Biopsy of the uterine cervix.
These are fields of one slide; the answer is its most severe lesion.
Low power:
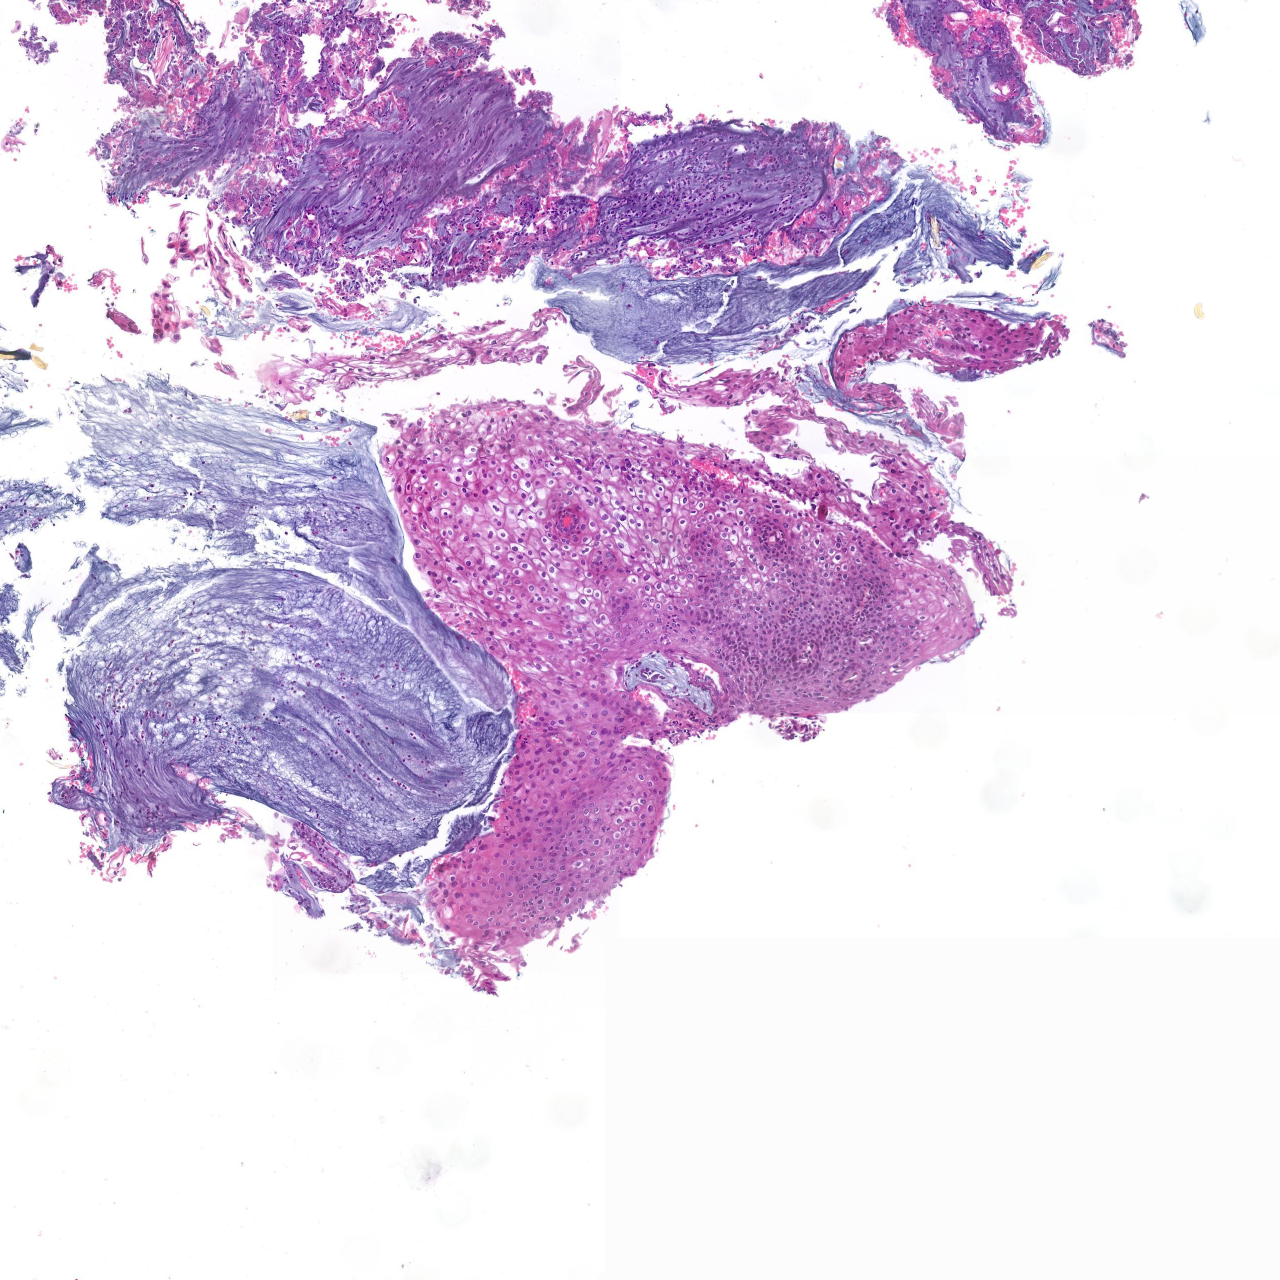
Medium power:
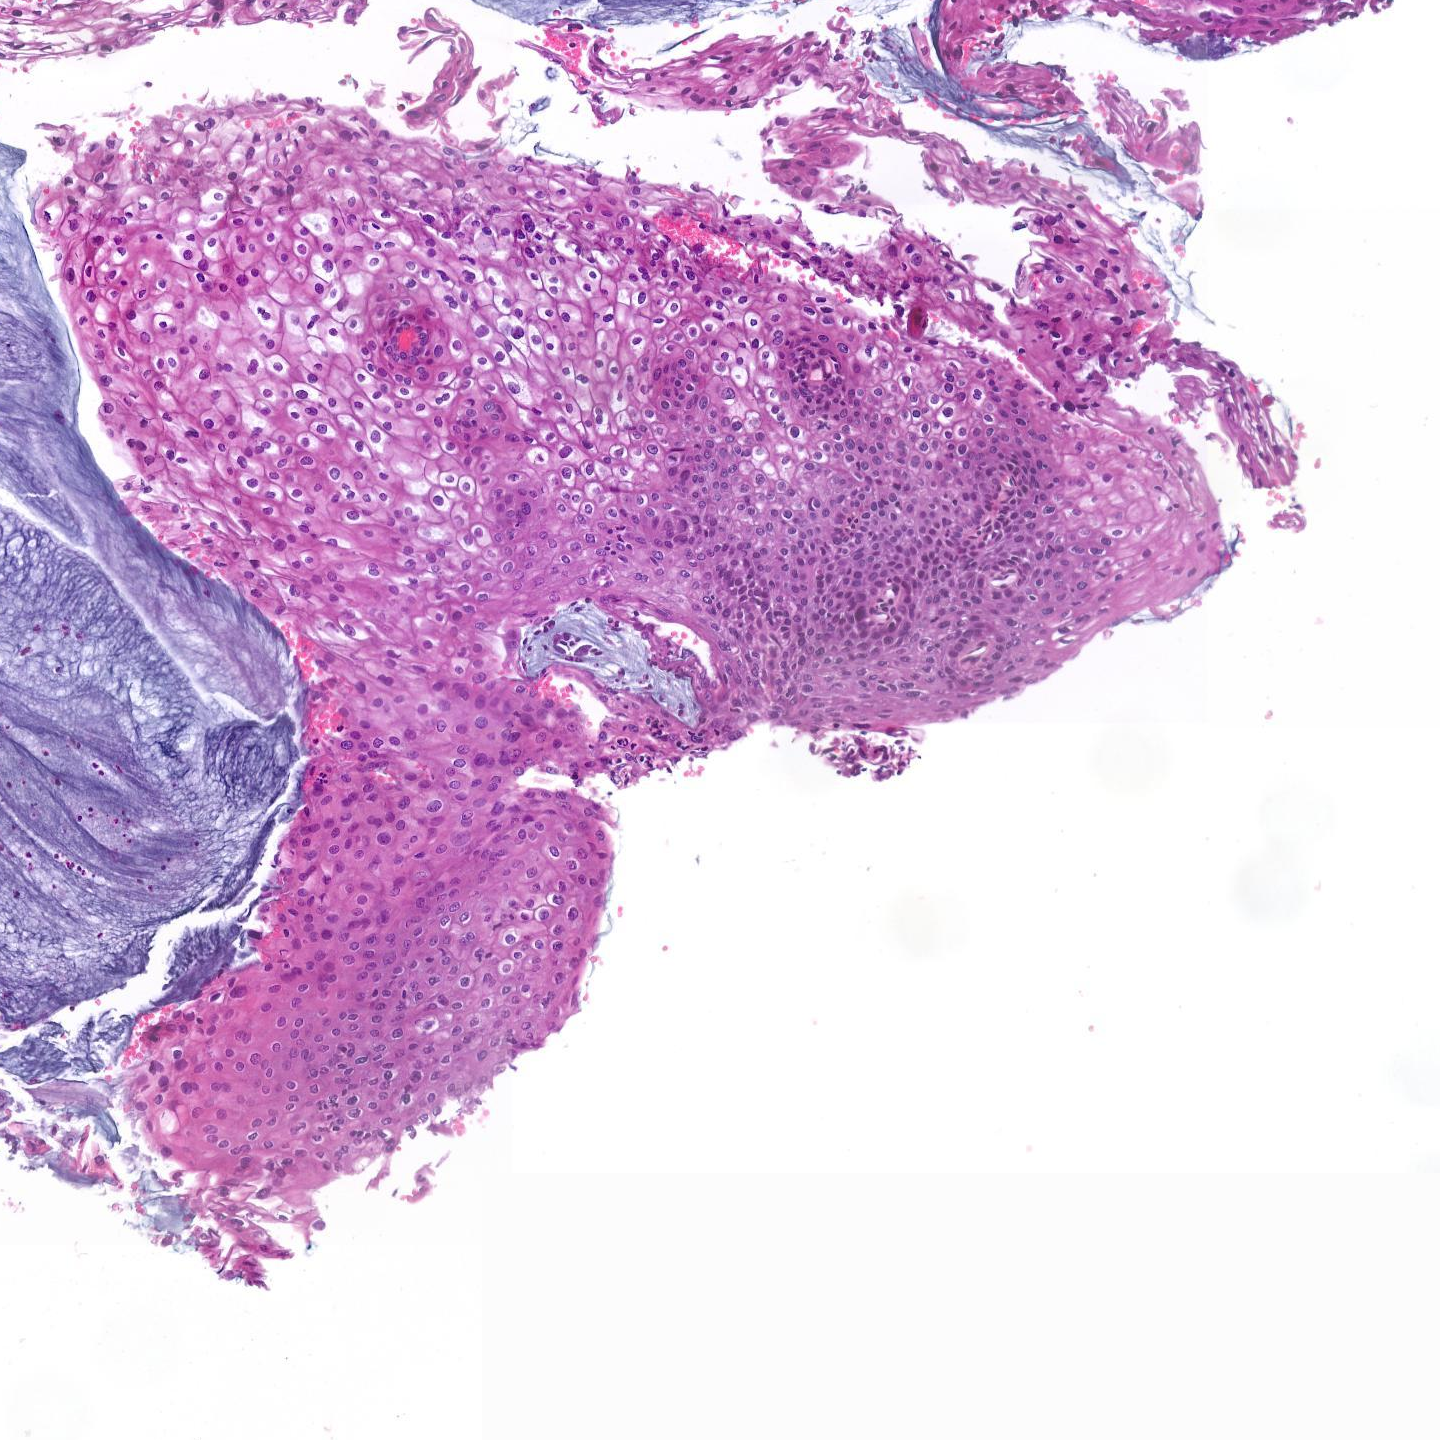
LSIL (low-grade squamous intraepithelial lesion).